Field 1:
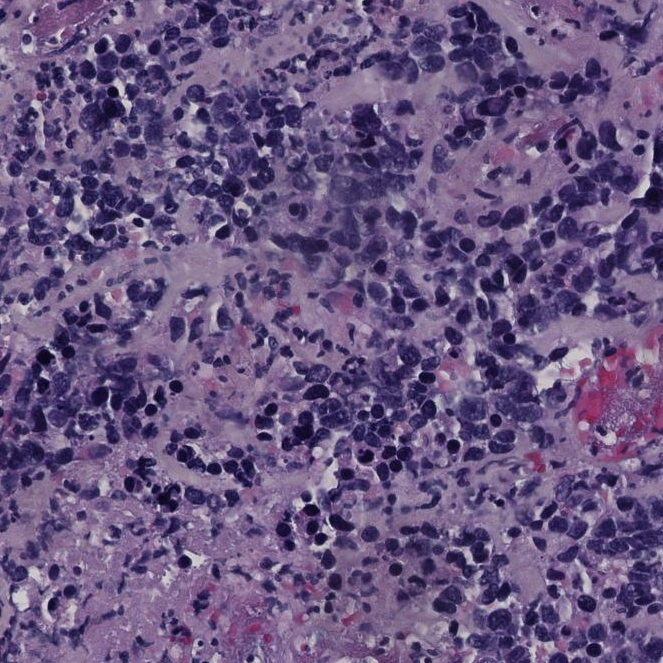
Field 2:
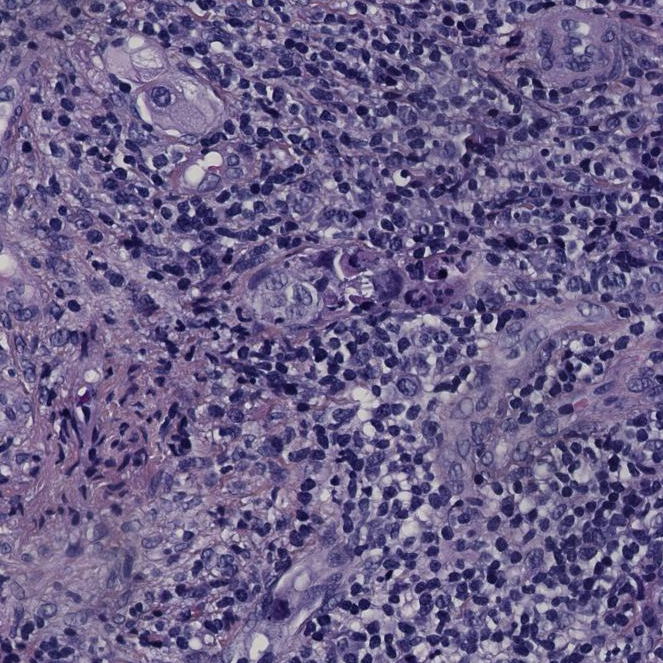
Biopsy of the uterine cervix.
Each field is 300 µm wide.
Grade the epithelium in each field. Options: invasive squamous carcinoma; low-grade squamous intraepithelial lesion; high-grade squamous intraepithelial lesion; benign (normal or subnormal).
Field 1: invasive squamous carcinoma.
Field 2: invasive squamous carcinoma.